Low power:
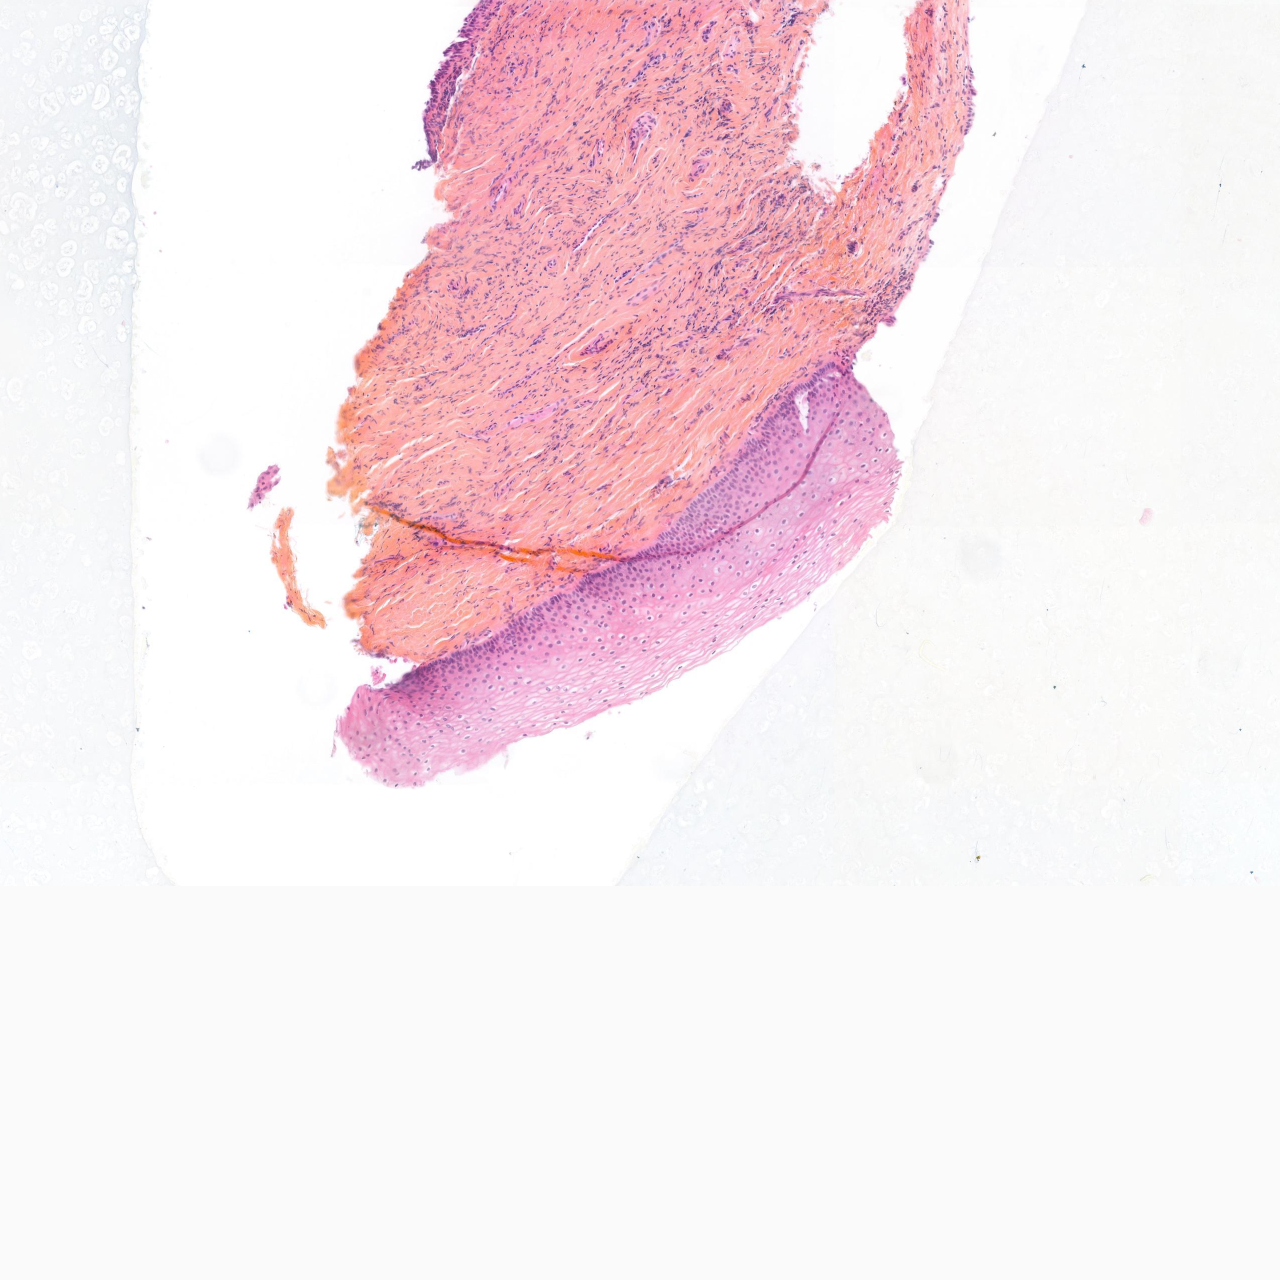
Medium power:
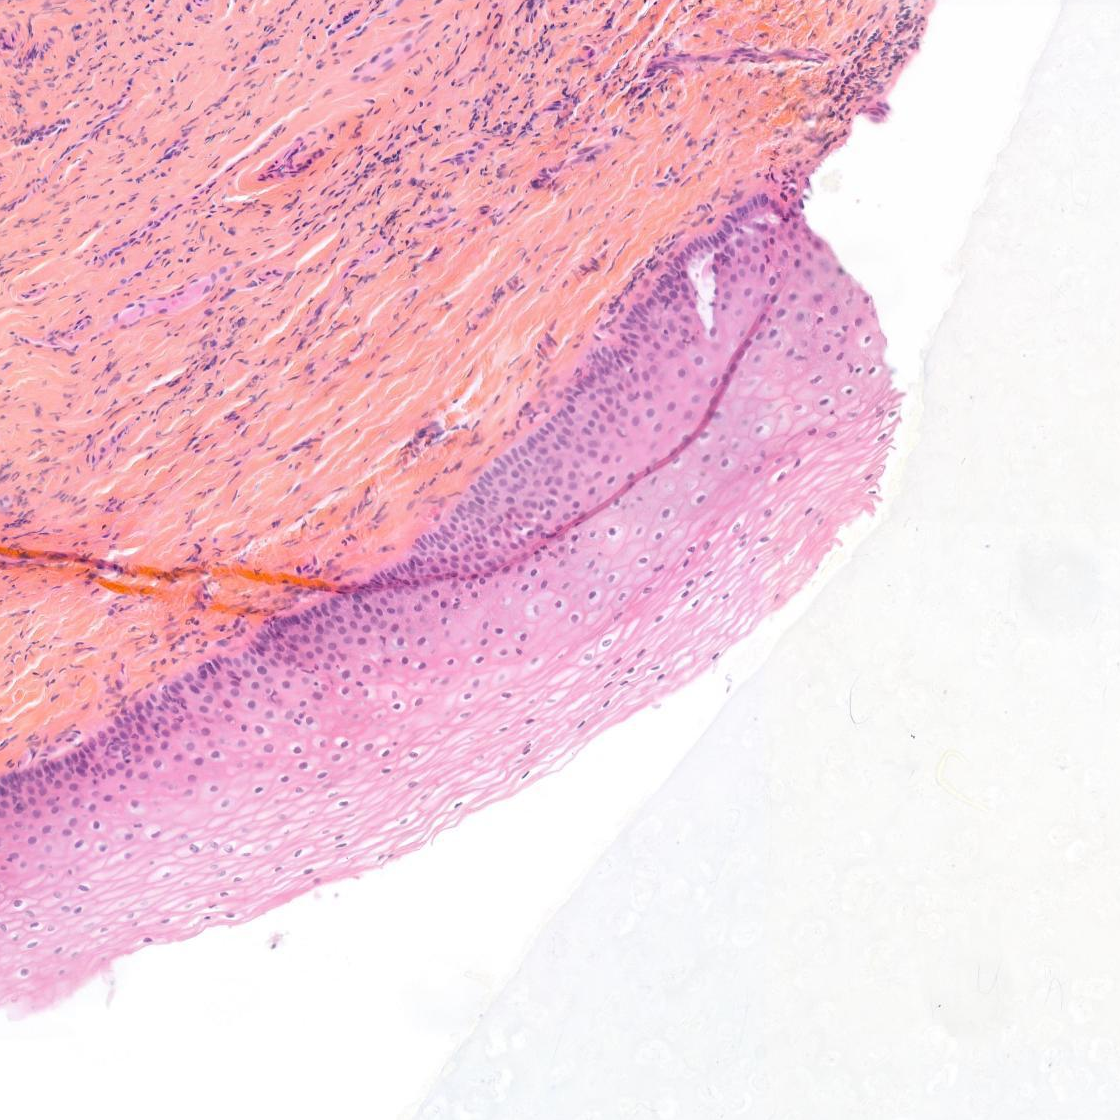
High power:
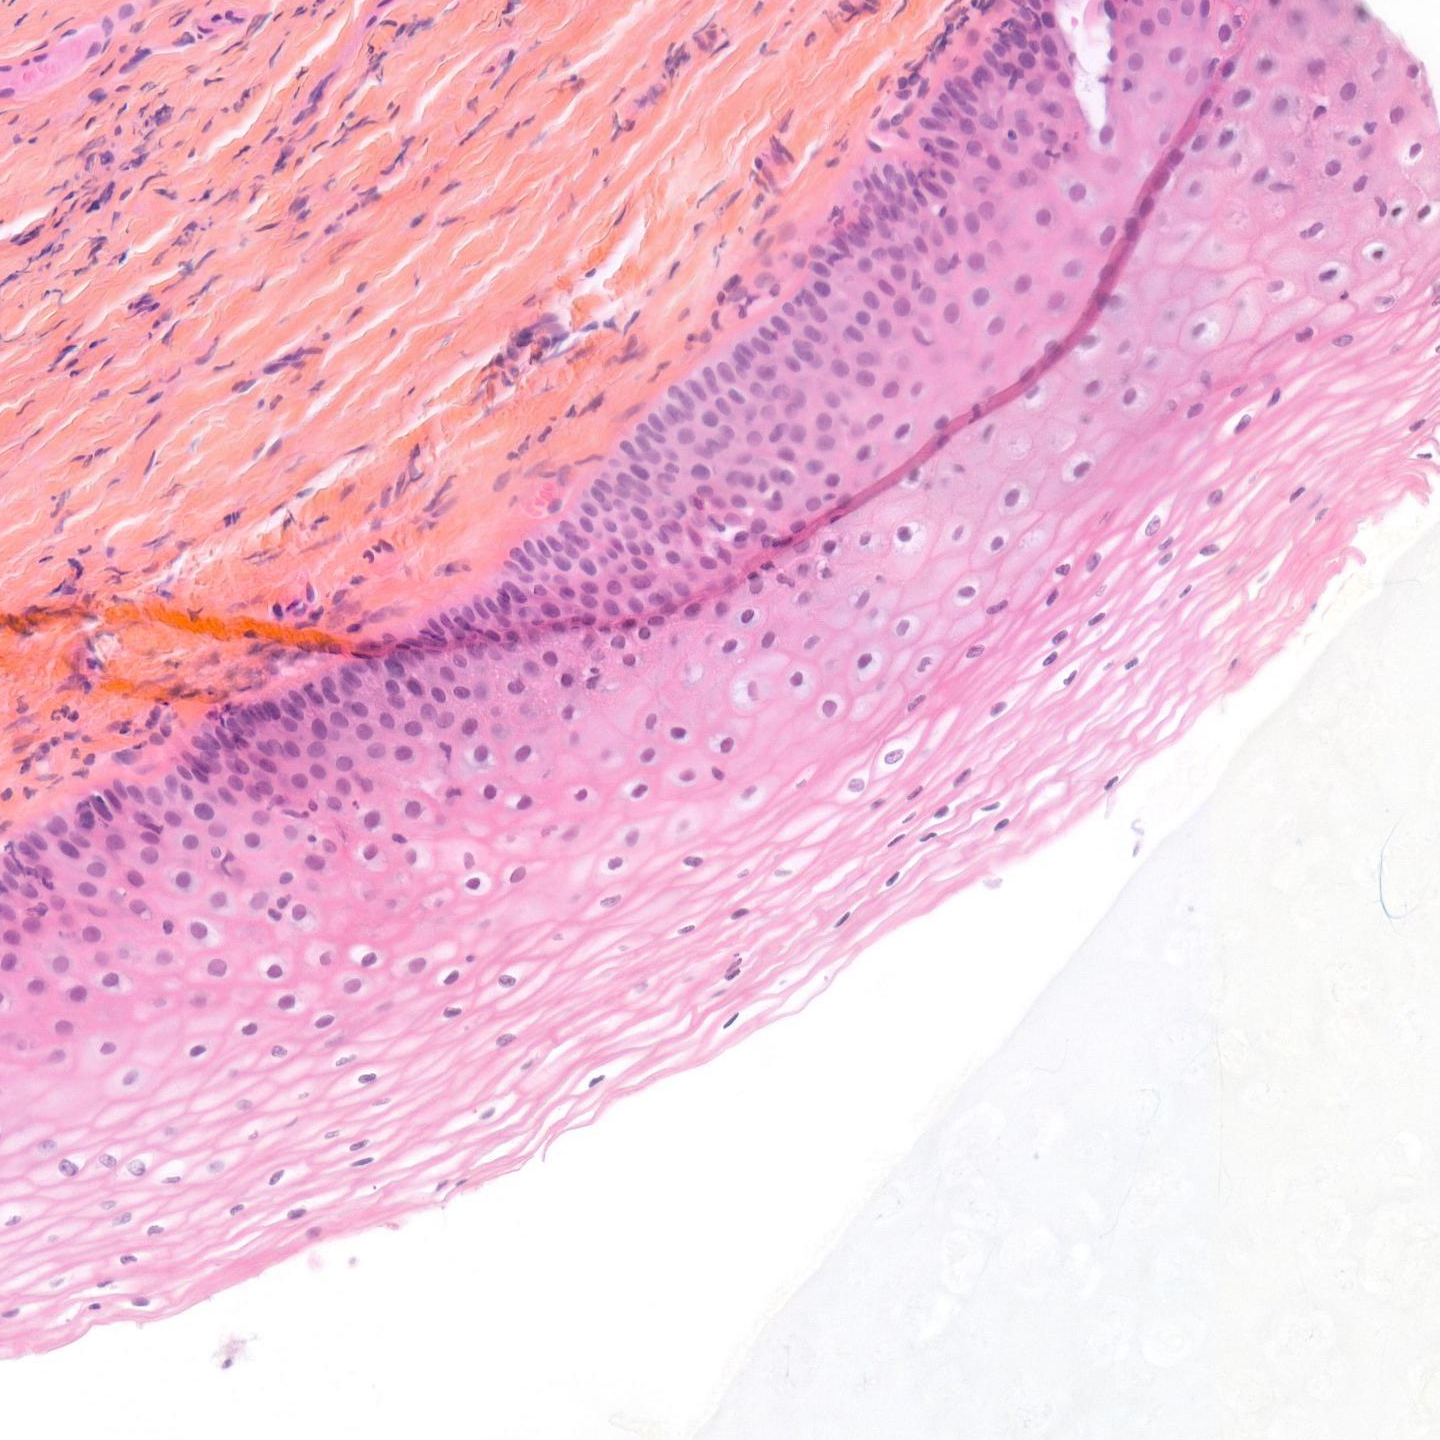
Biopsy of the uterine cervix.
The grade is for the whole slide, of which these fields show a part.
Benign (normal or subnormal).